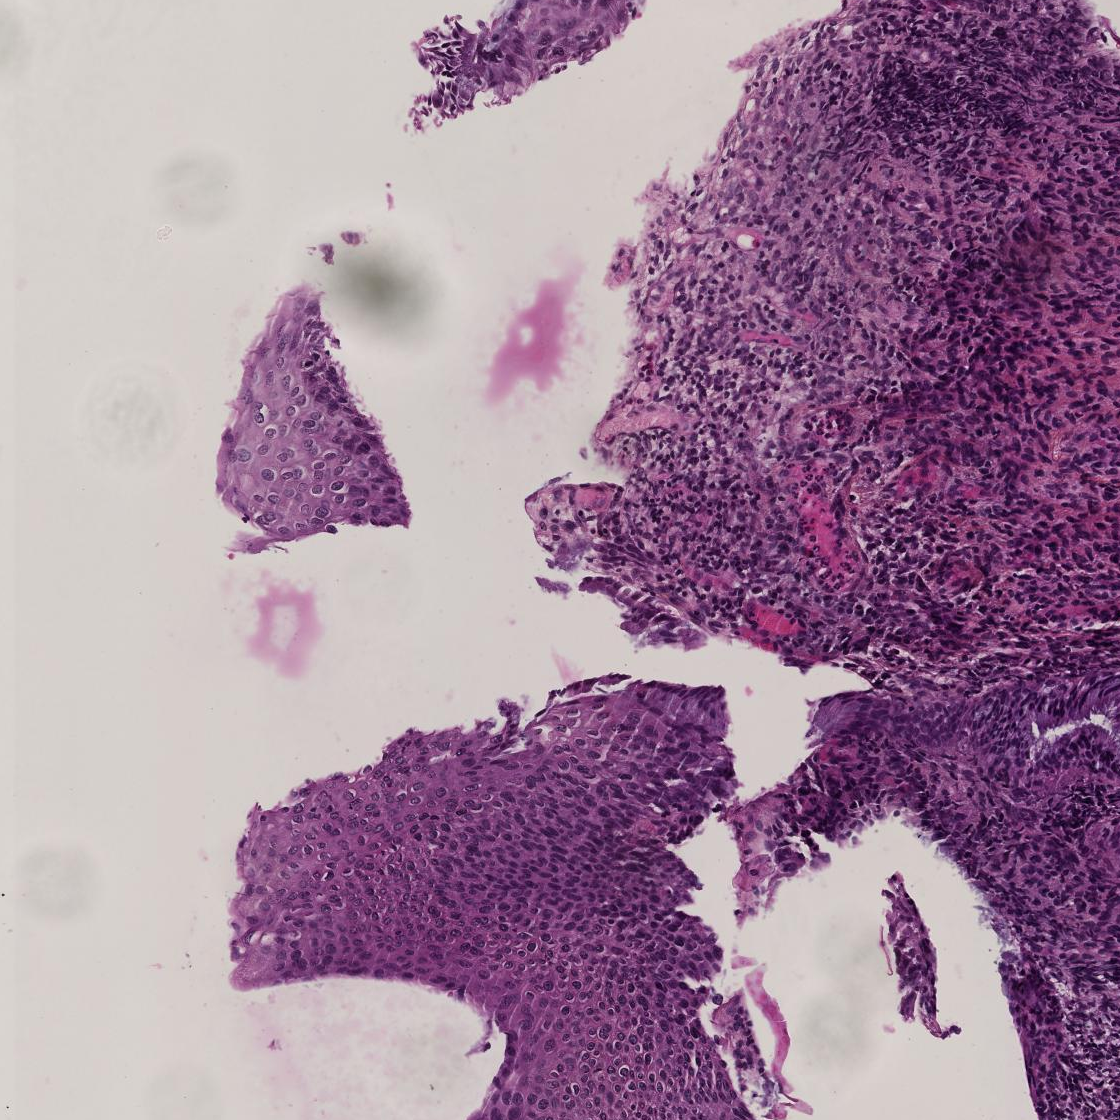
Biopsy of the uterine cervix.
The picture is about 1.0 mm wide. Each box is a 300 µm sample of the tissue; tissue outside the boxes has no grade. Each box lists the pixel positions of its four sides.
HSIL (high-grade squamous intraepithelial lesion): left=627, top=38, right=959, bottom=370; left=375, top=642, right=707, bottom=974